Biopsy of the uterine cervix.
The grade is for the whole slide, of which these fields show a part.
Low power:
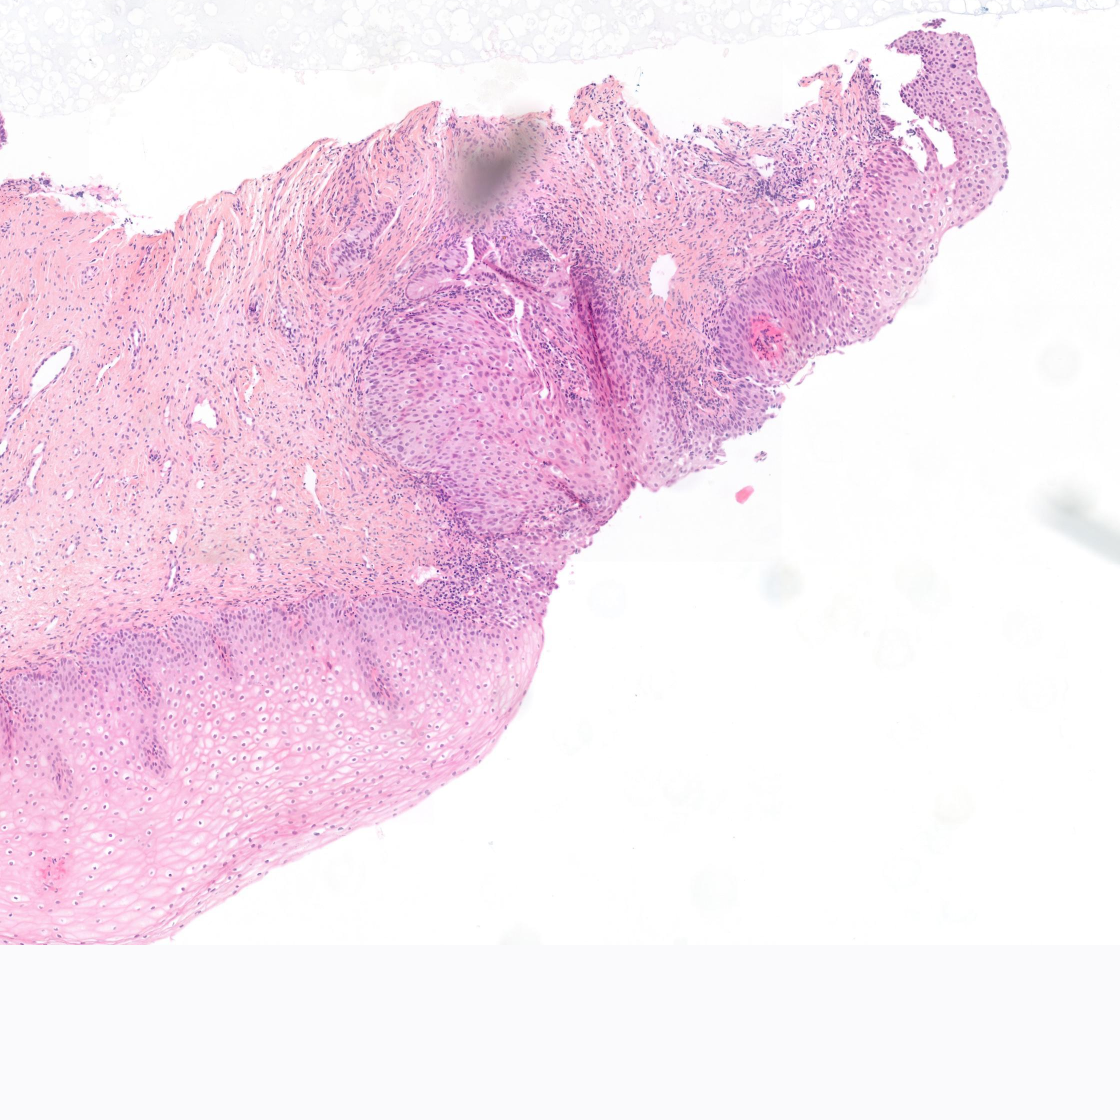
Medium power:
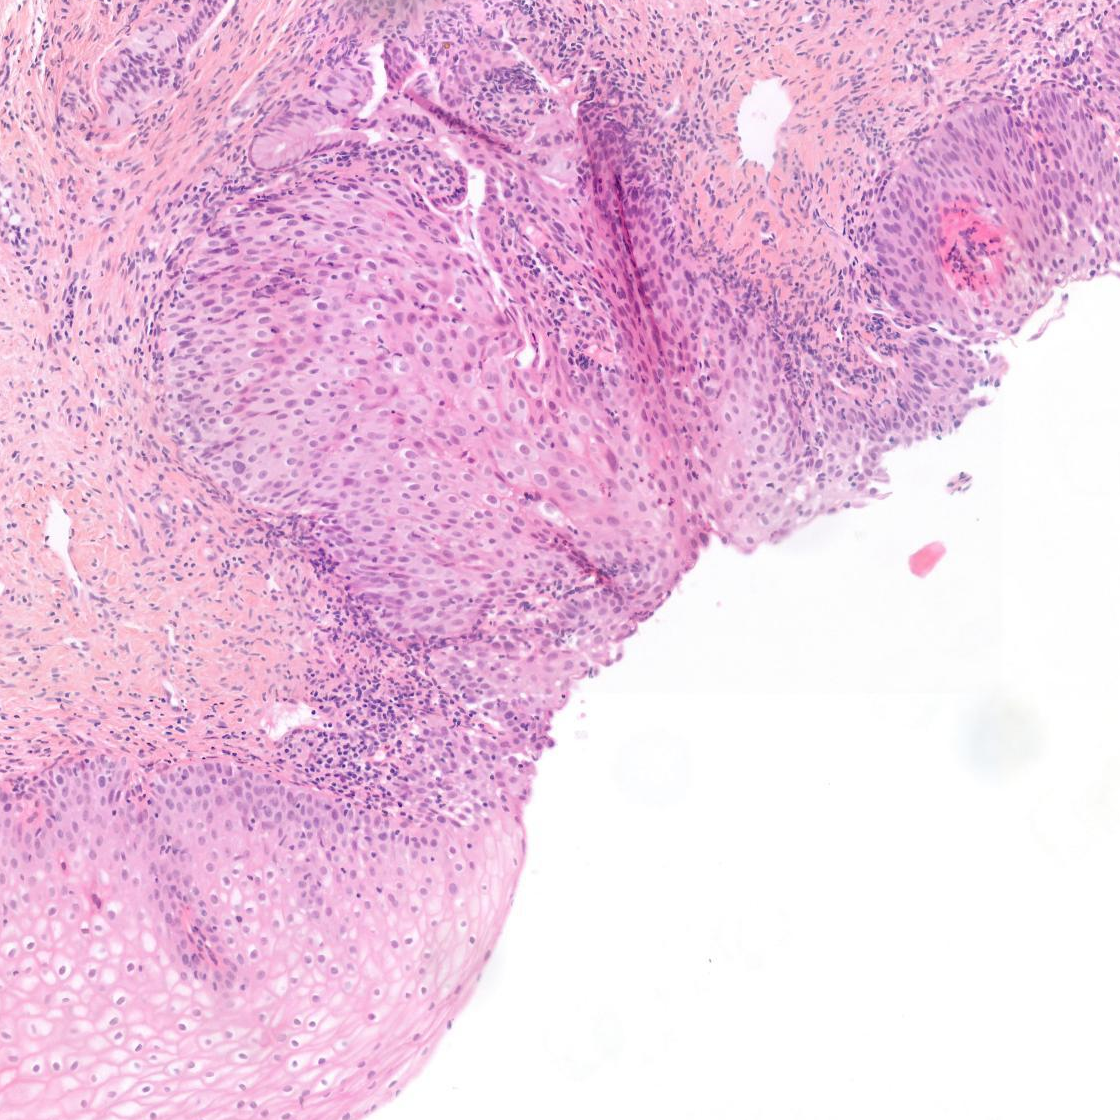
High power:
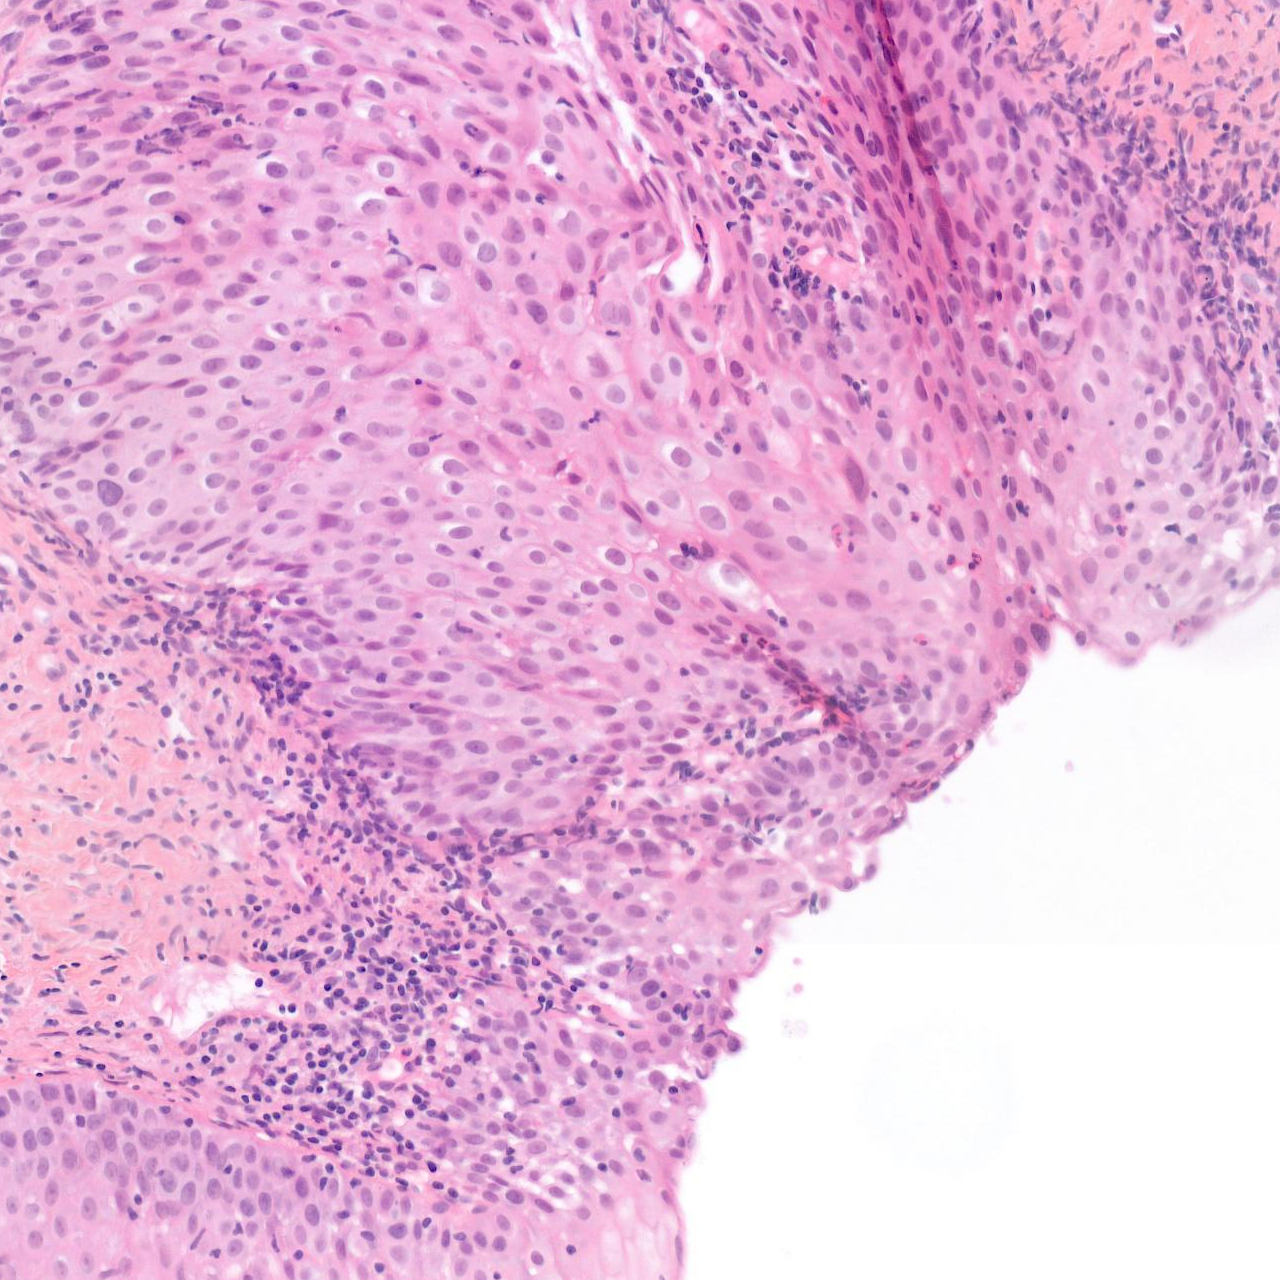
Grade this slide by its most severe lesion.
Most severe finding on the slide: HSIL (high-grade squamous intraepithelial lesion).